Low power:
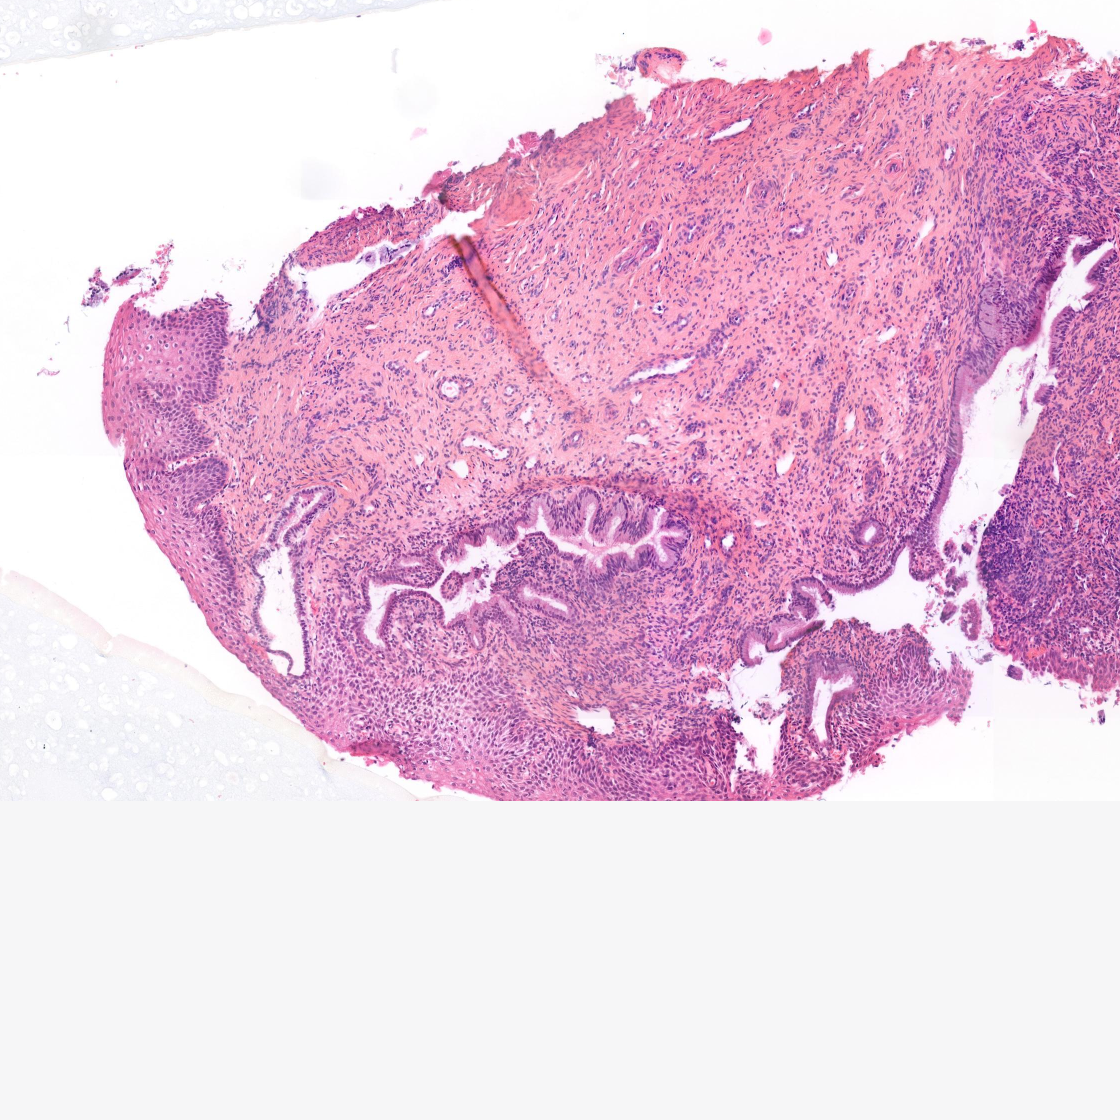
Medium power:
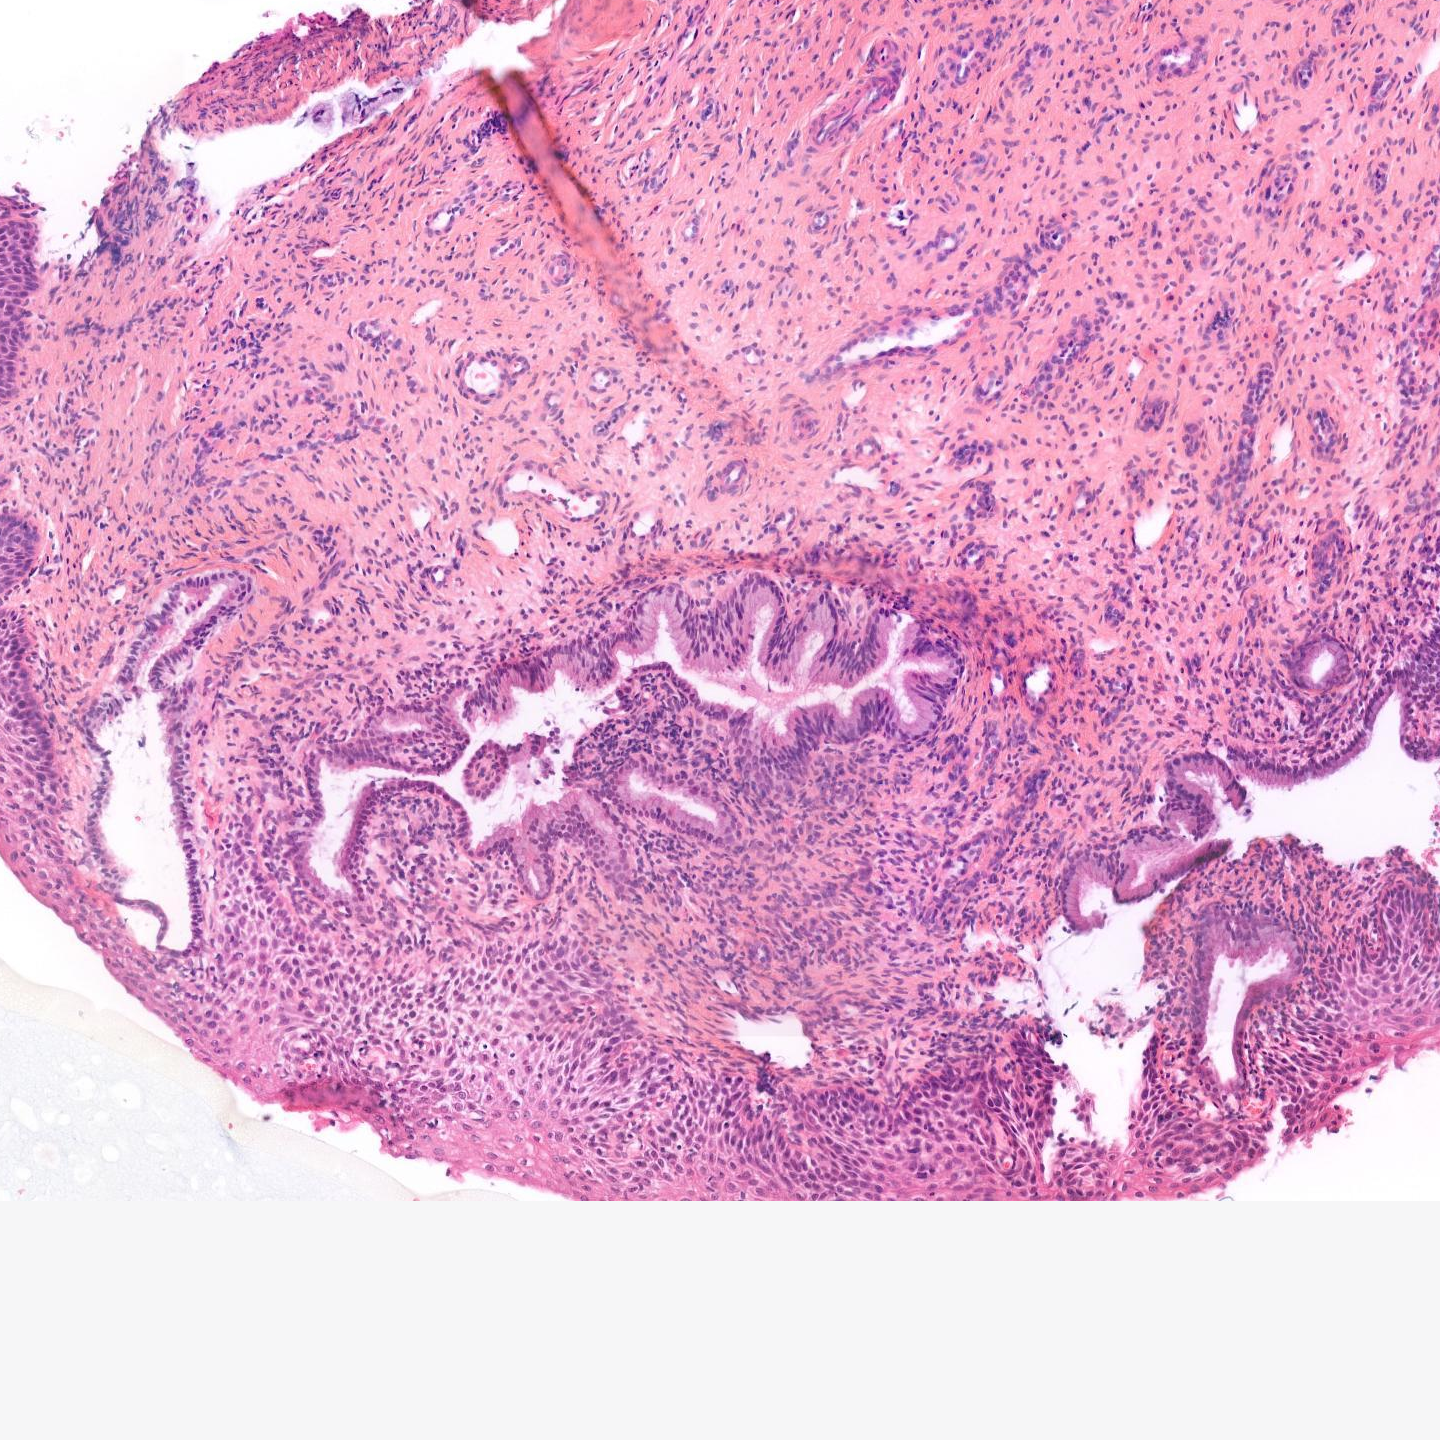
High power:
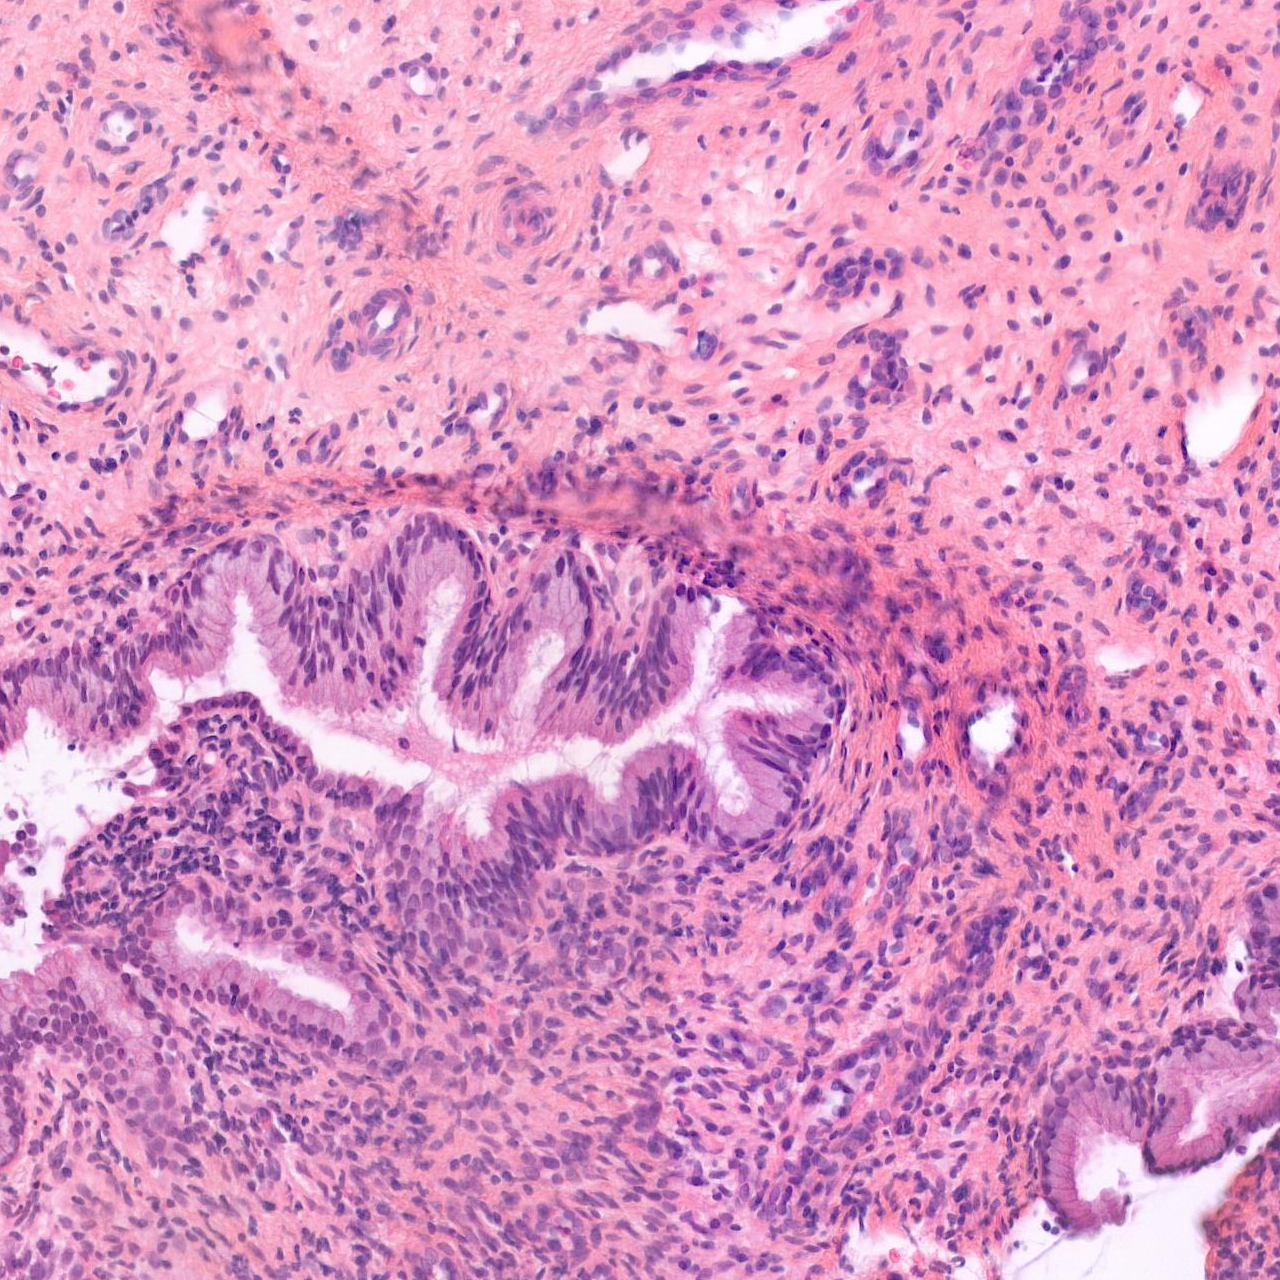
Cervical biopsy.
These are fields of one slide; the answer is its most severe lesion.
Benign (normal or subnormal).